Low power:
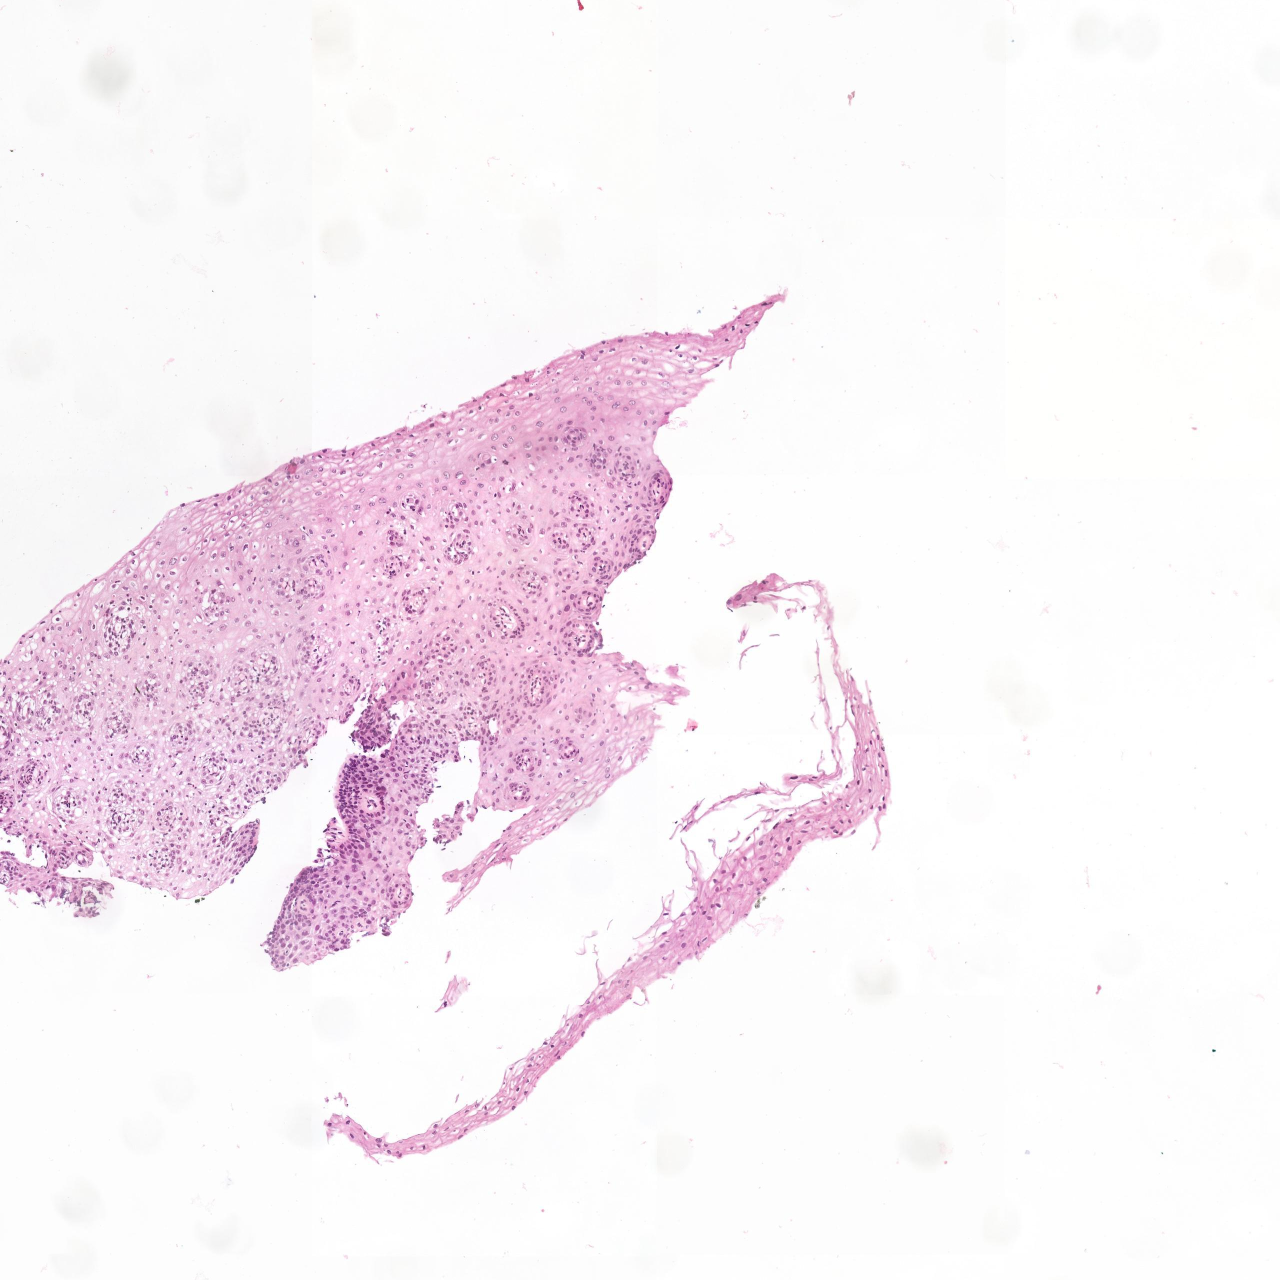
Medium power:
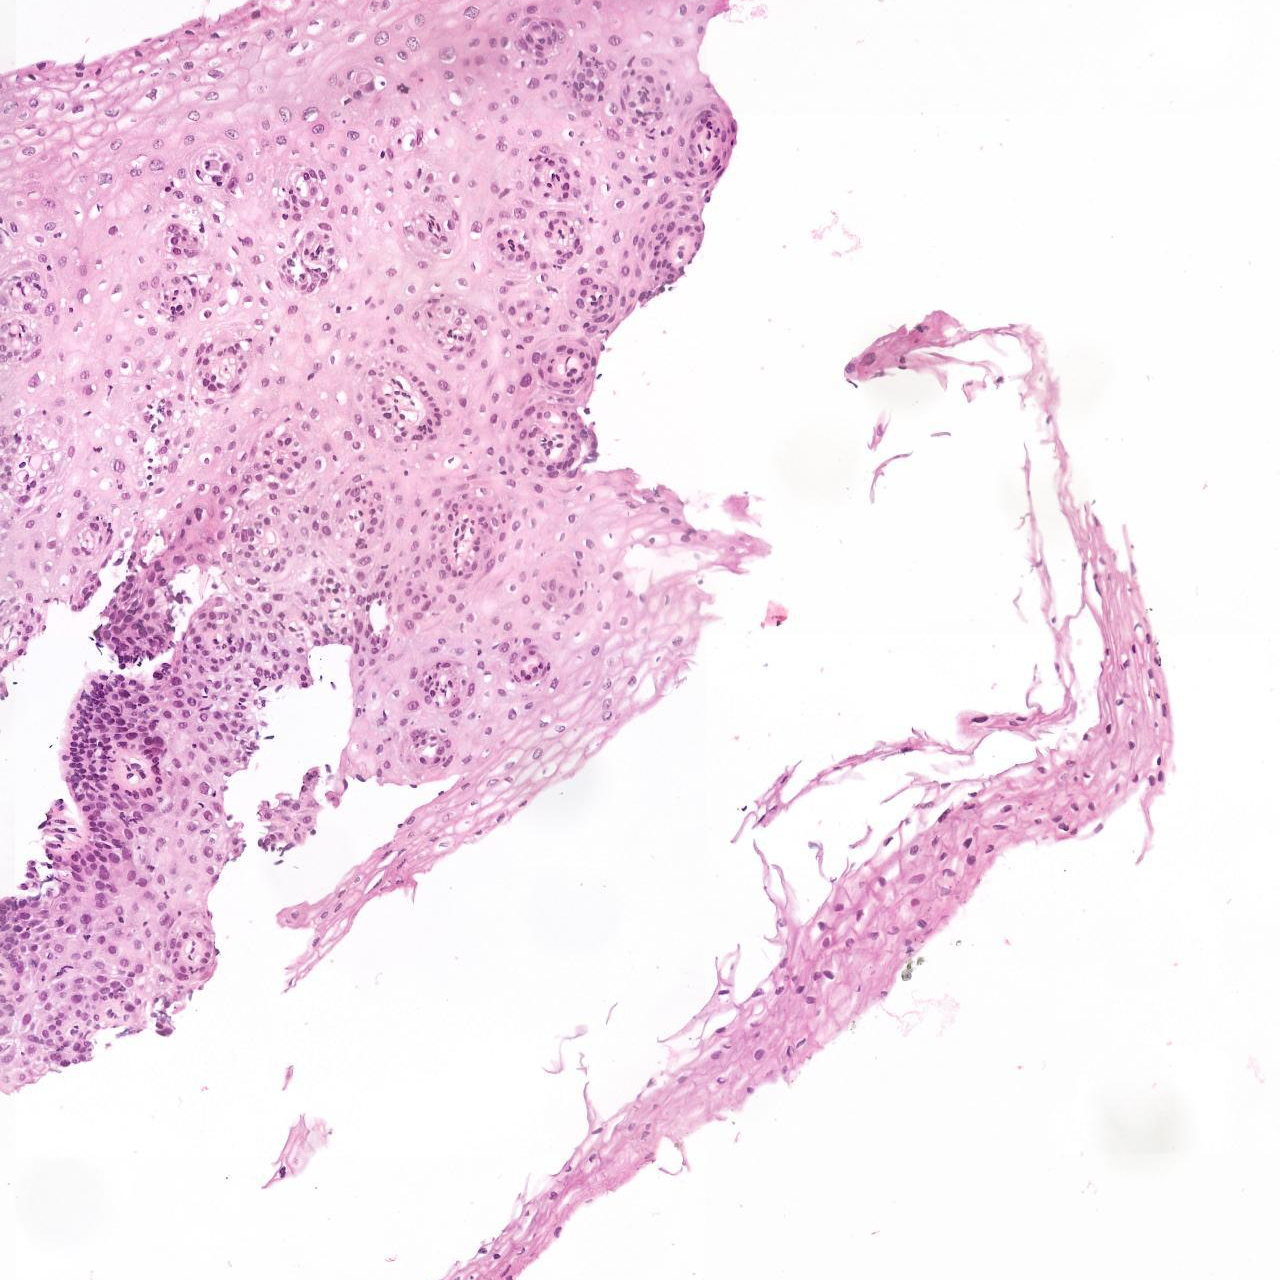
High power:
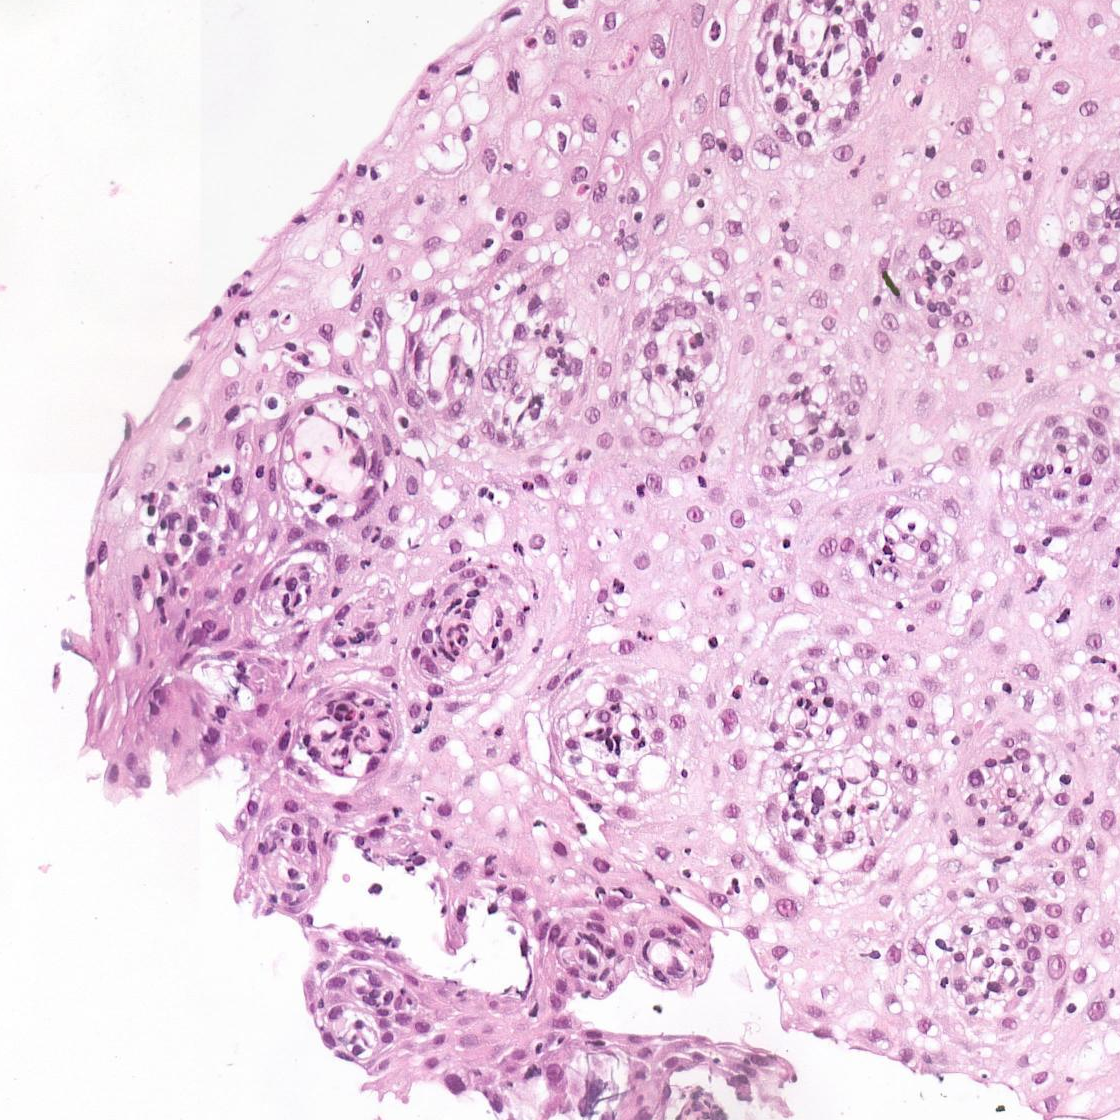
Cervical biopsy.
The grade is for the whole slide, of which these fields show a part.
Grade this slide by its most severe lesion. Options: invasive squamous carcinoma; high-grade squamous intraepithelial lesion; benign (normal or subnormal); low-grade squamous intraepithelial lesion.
Benign (normal or subnormal).